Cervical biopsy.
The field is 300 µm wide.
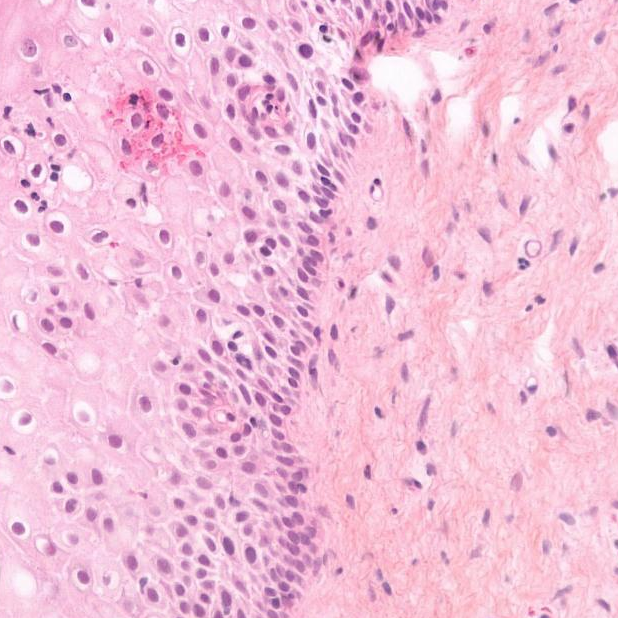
Benign (normal or subnormal).